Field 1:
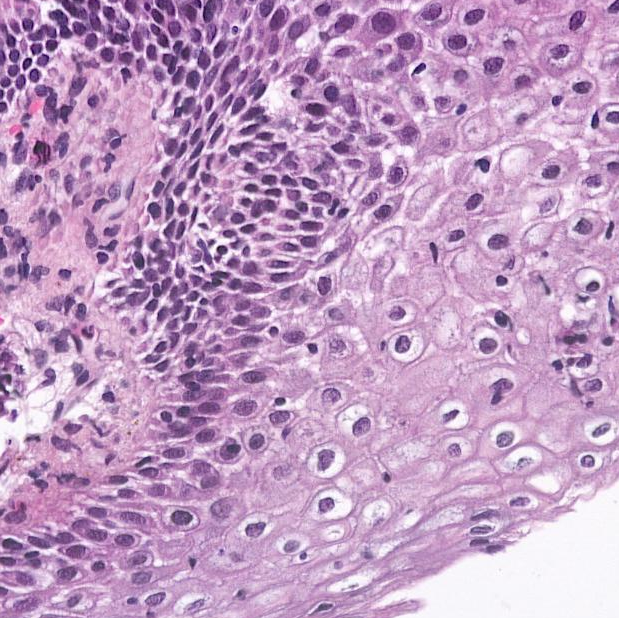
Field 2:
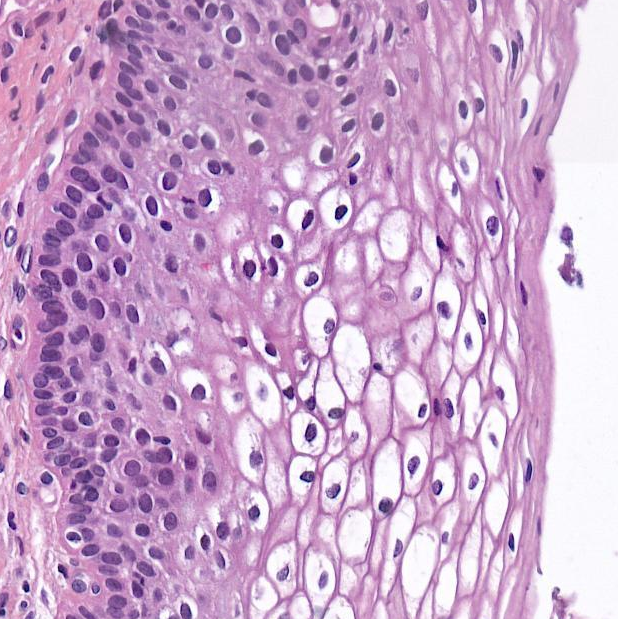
Biopsy of the uterine cervix.
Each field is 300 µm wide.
Field 1: benign (normal or subnormal).
Field 2: benign (normal or subnormal).